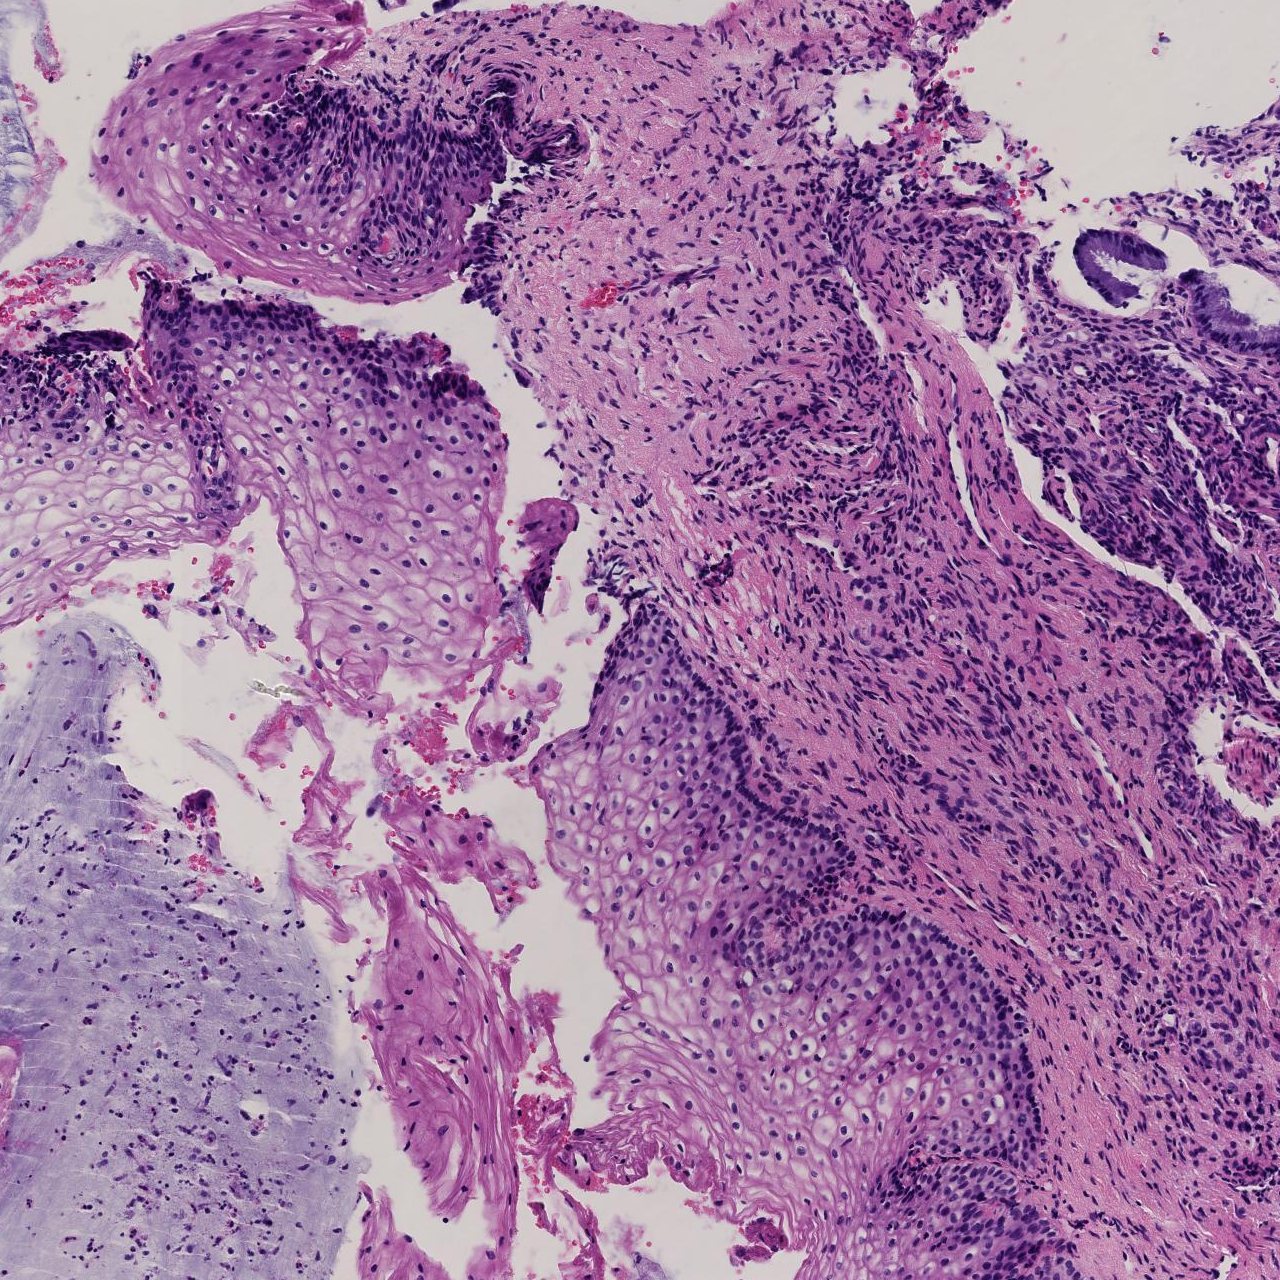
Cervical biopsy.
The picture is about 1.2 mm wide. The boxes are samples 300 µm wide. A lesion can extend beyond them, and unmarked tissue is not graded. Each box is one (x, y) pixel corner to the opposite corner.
Benign: (602, 643) to (933, 974)